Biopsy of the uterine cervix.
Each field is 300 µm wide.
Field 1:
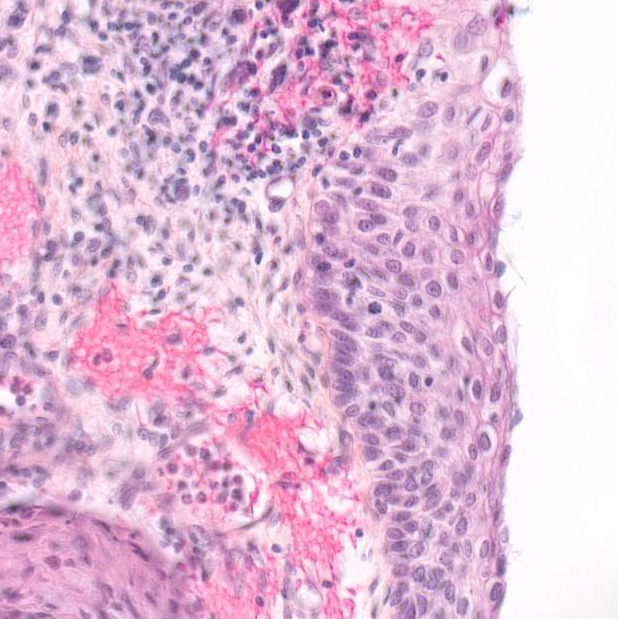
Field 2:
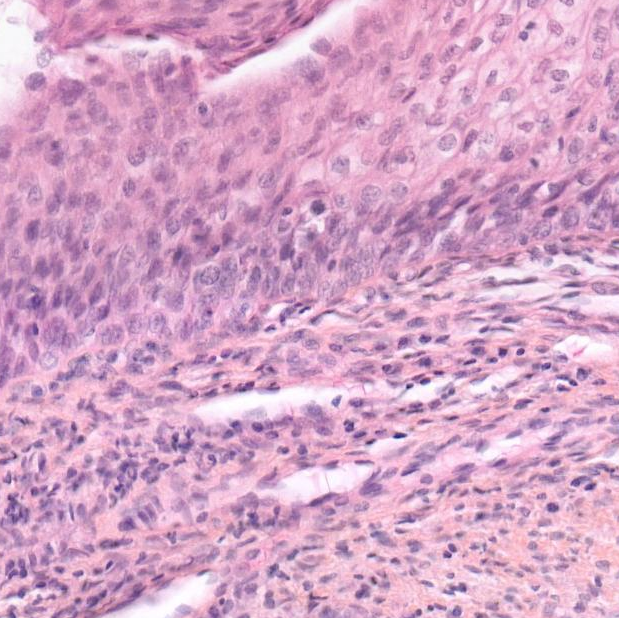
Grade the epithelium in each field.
Field 1: low-grade squamous intraepithelial lesion.
Field 2: low-grade squamous intraepithelial lesion.